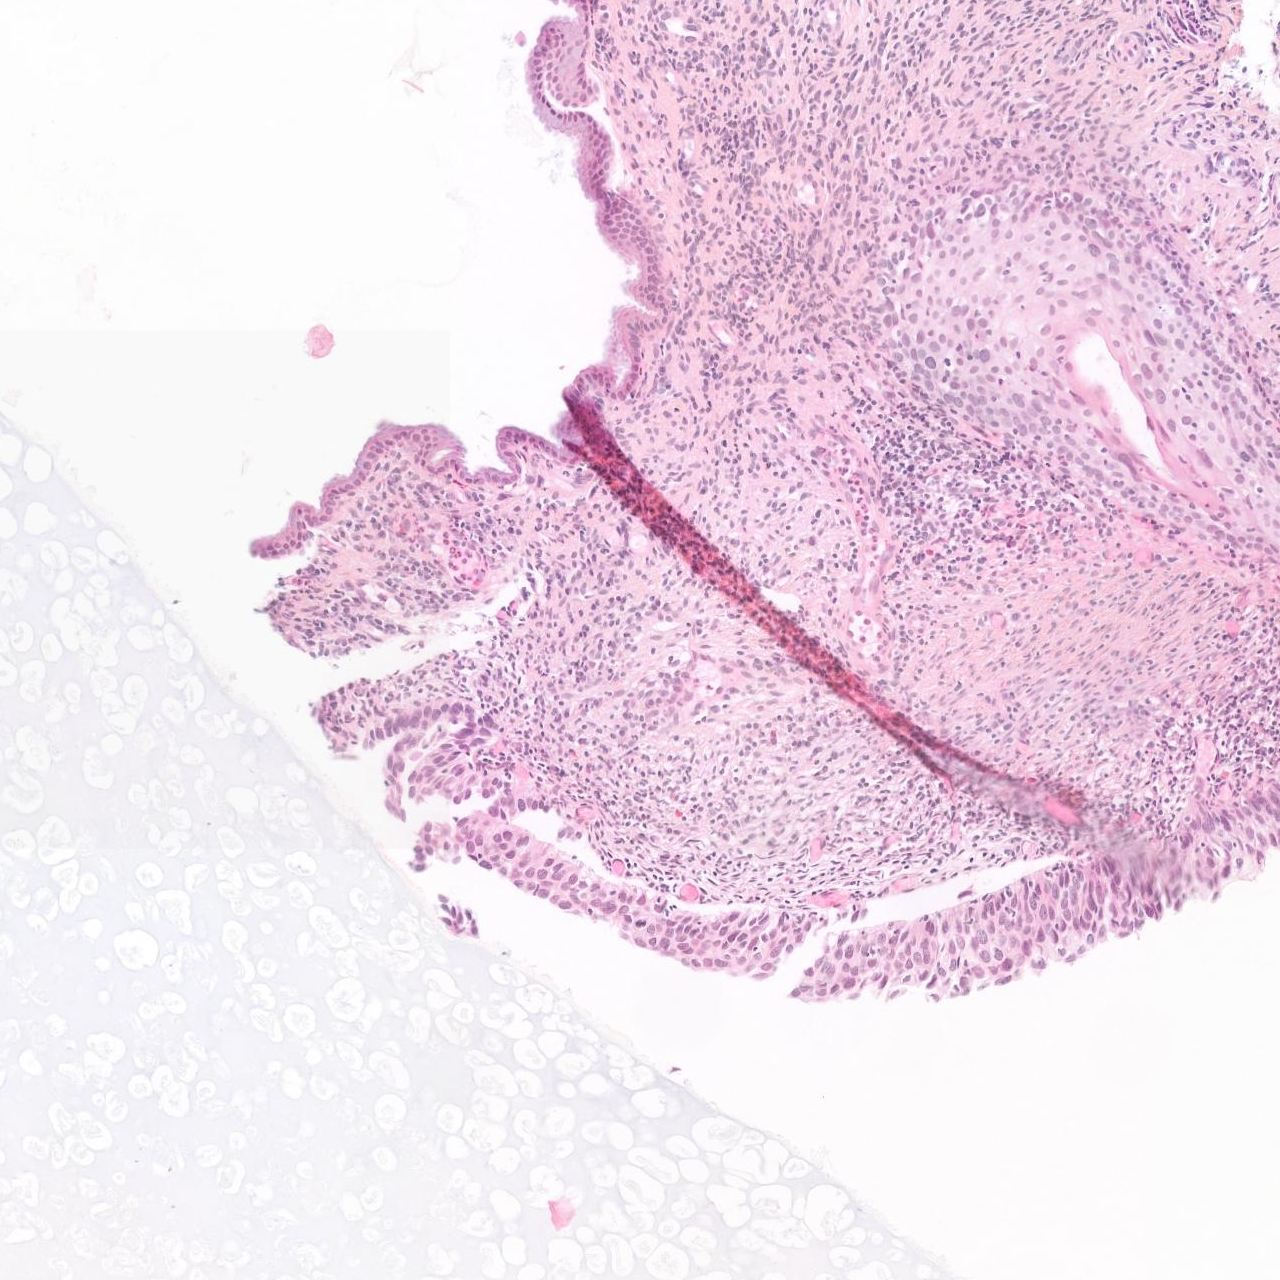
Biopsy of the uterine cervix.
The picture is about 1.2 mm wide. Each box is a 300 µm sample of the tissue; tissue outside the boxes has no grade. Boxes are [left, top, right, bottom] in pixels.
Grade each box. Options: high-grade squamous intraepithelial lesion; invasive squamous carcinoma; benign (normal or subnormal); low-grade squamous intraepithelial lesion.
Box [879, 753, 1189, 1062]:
High-grade squamous intraepithelial lesion.
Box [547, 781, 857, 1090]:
High-grade squamous intraepithelial lesion.